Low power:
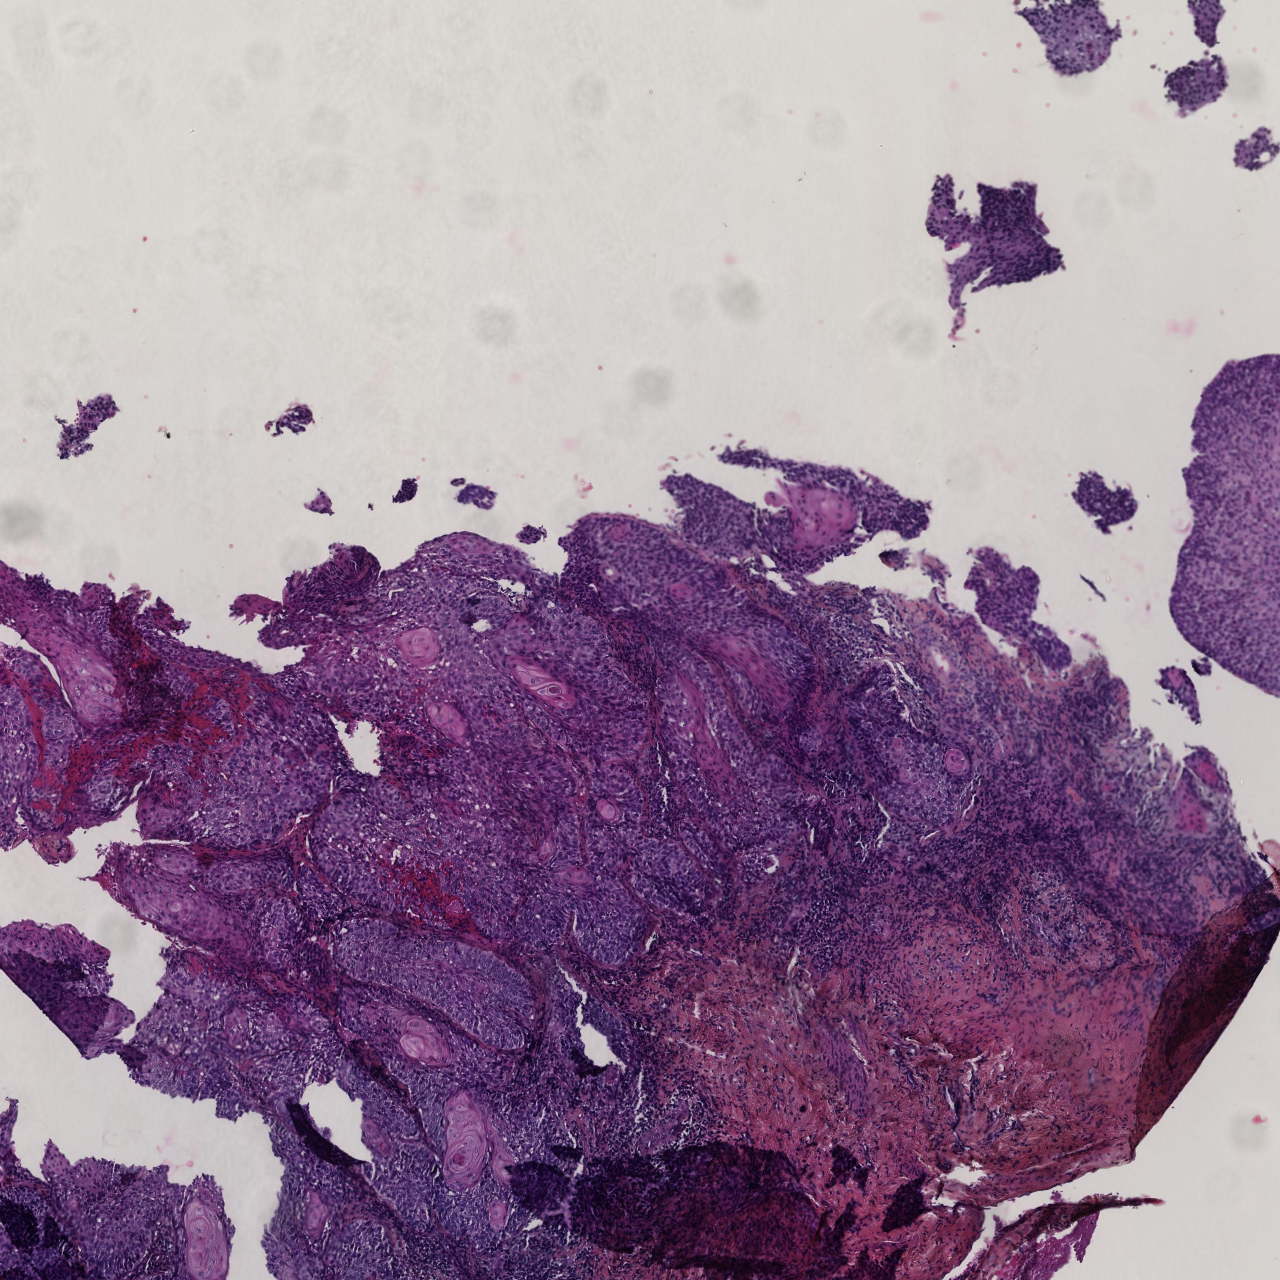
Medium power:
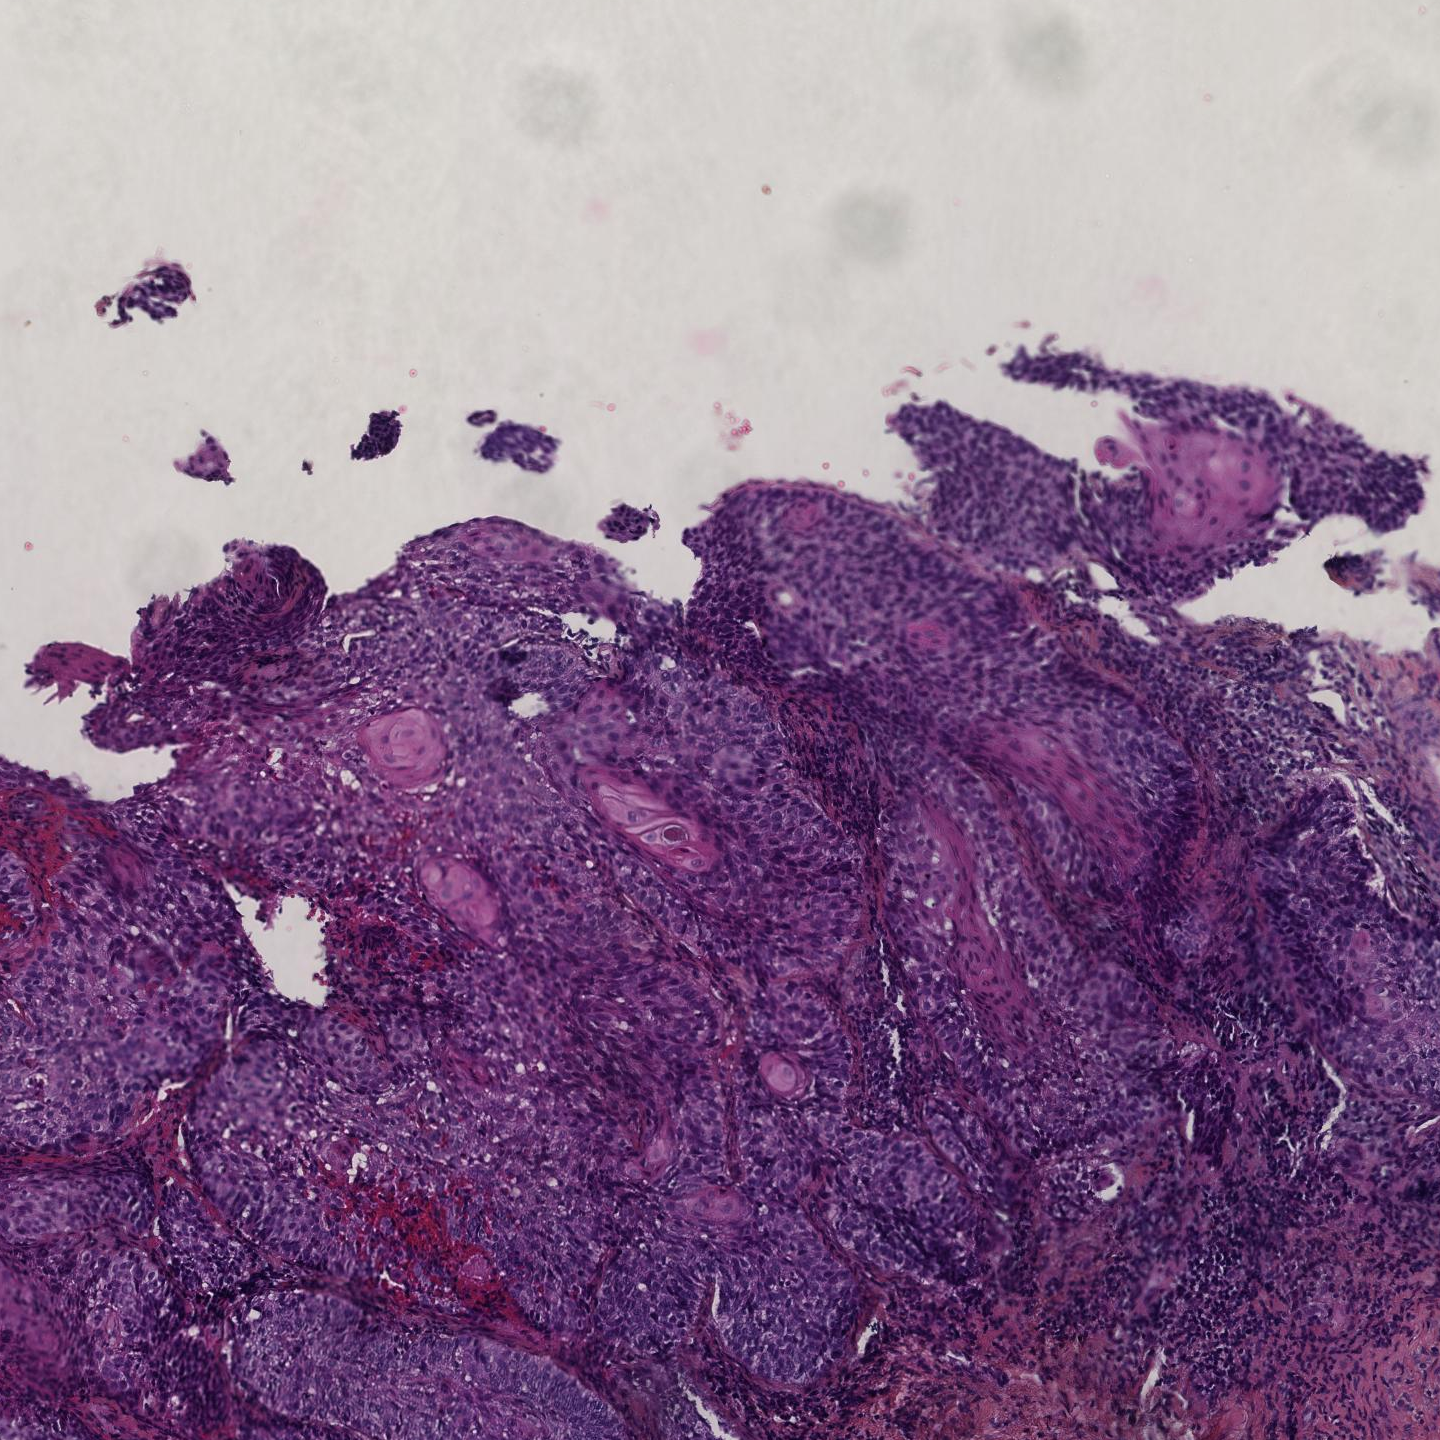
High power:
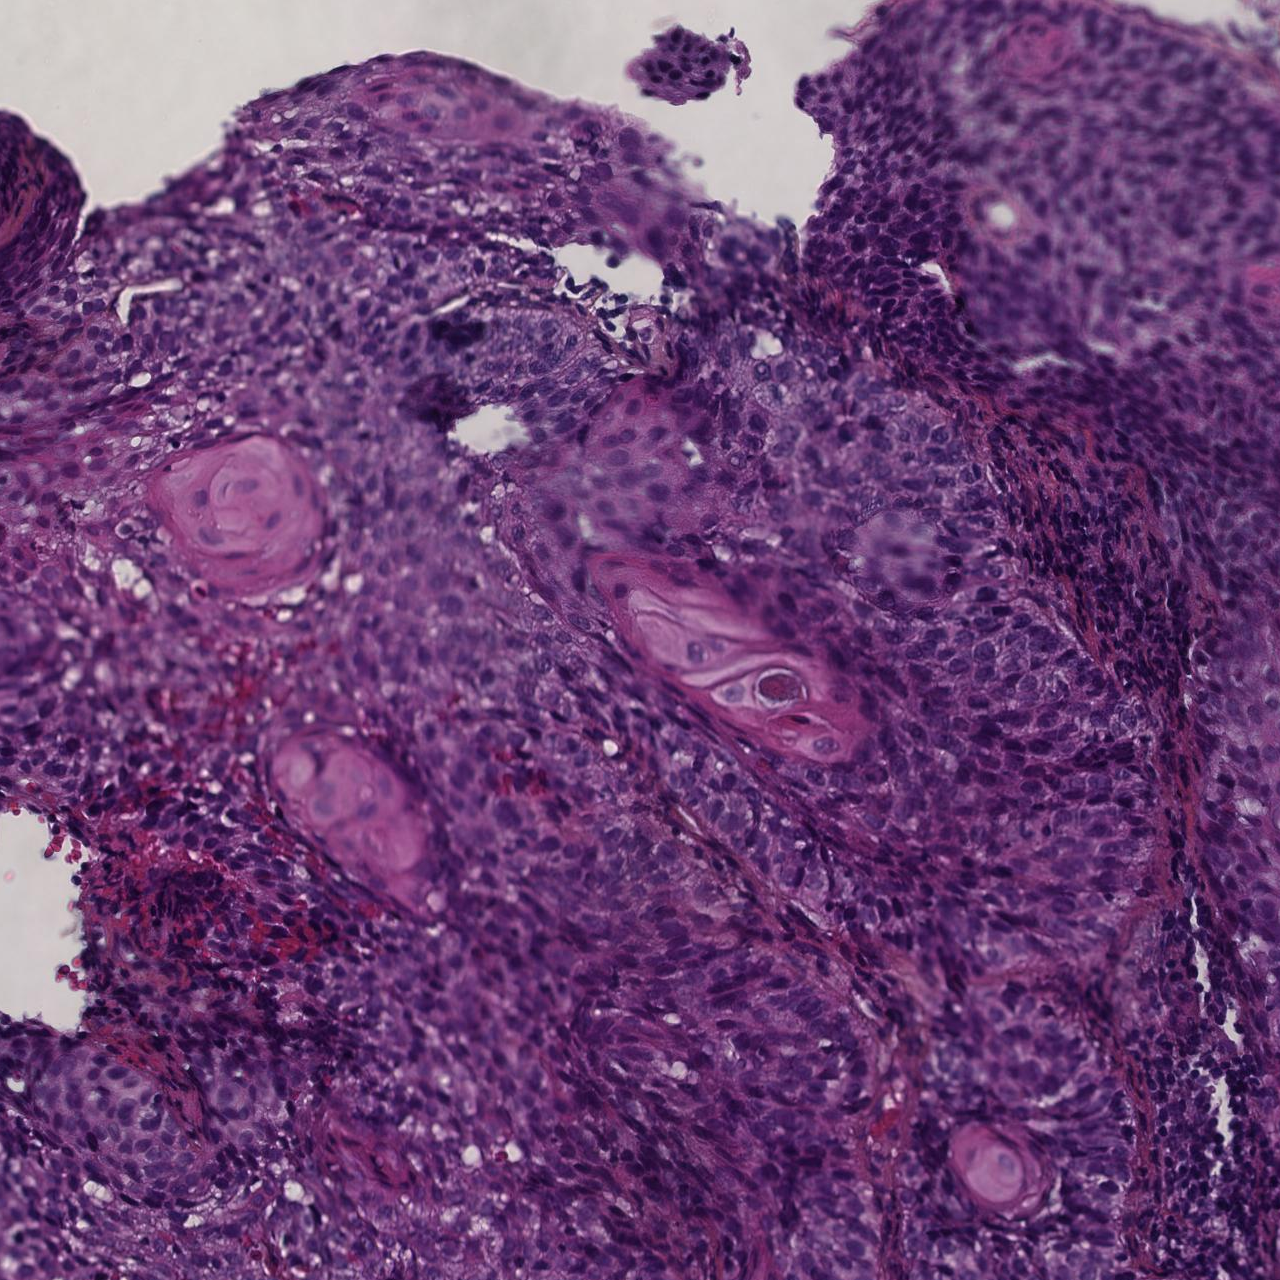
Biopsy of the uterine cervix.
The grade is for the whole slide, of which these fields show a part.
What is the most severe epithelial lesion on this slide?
Most severe finding on the slide: invasive cancer (squamous carcinoma).